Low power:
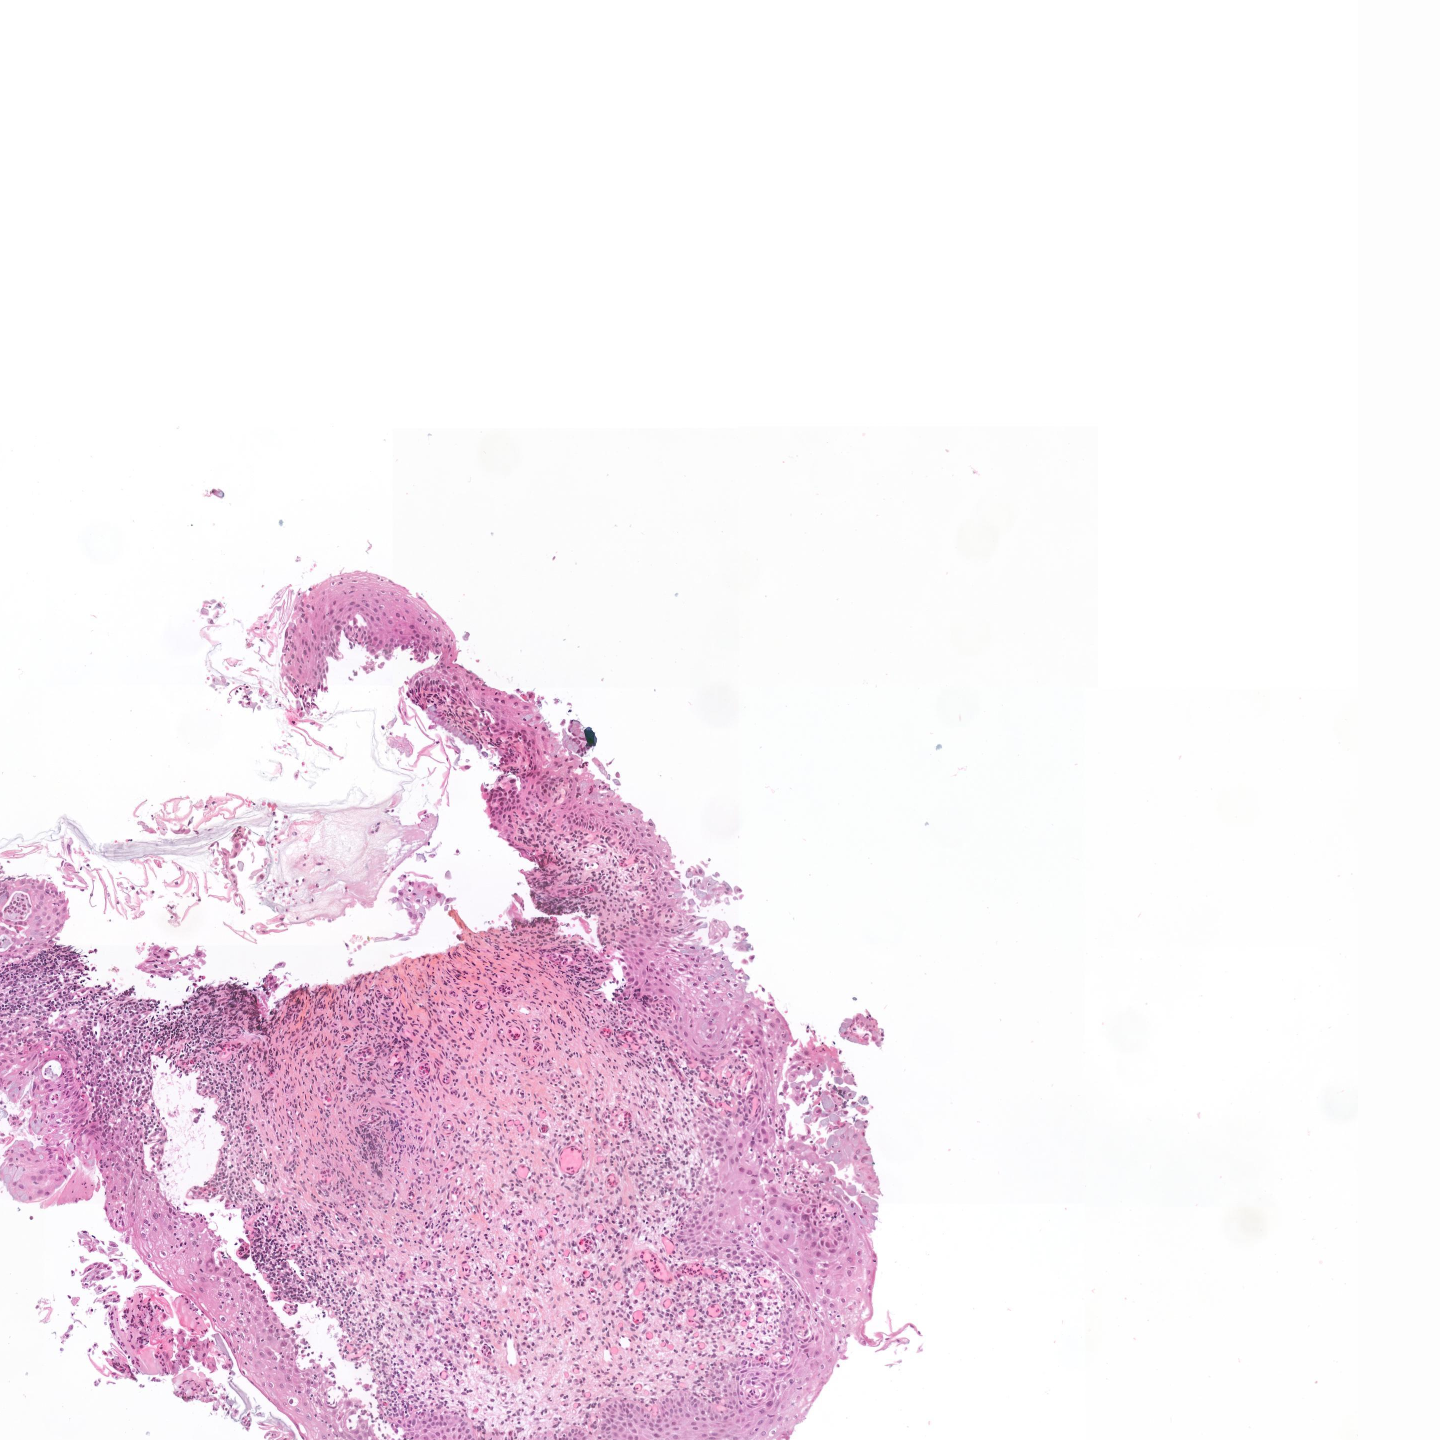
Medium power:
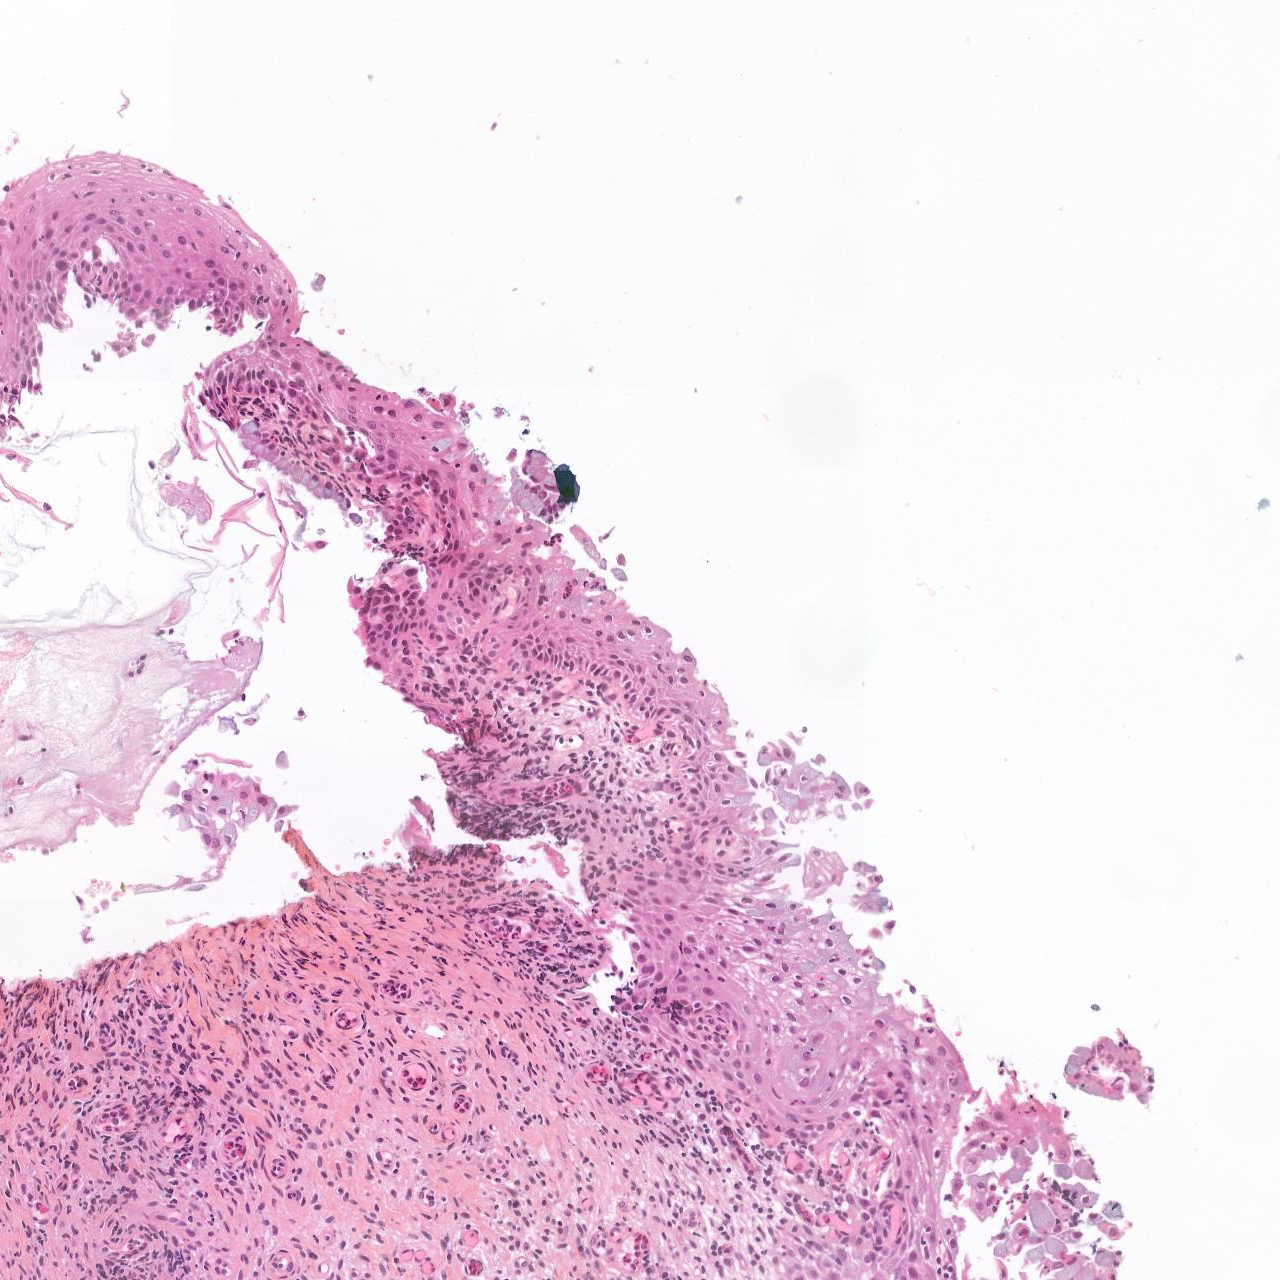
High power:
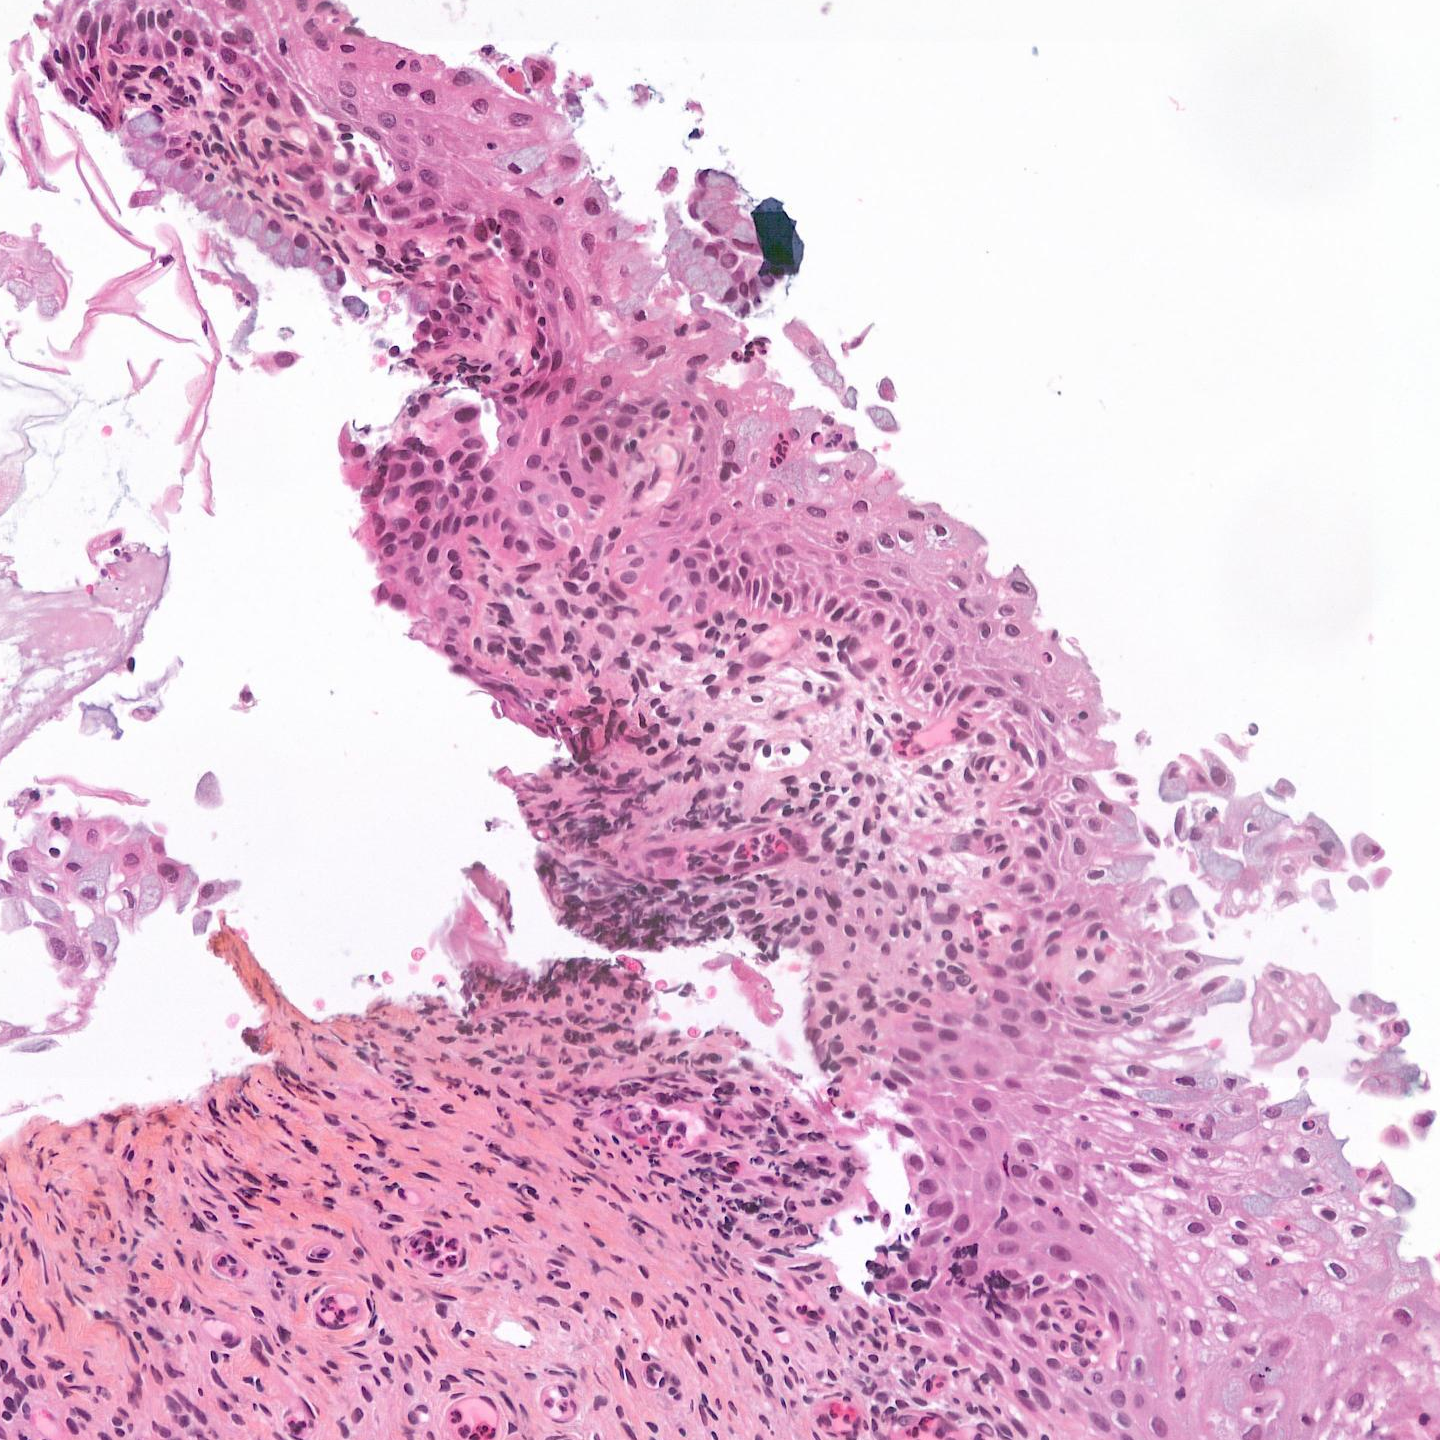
Cervical biopsy.
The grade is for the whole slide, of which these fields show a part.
Most severe finding on the slide: benign.